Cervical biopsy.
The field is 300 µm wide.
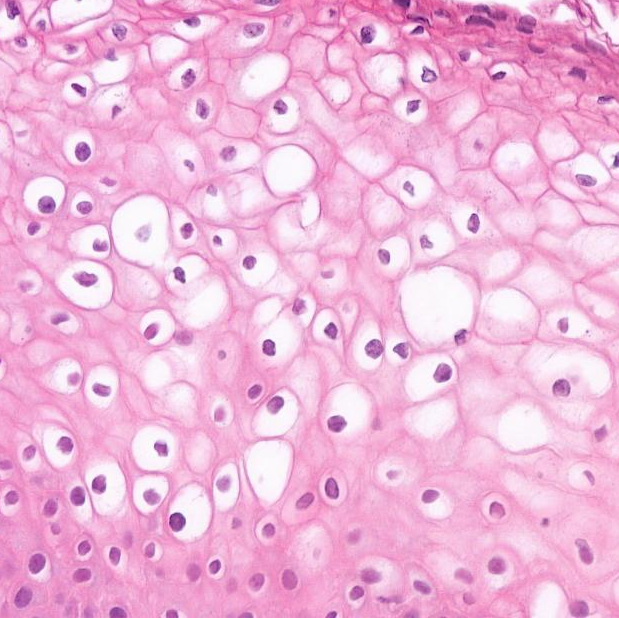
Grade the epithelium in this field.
Low-grade squamous intraepithelial lesion.